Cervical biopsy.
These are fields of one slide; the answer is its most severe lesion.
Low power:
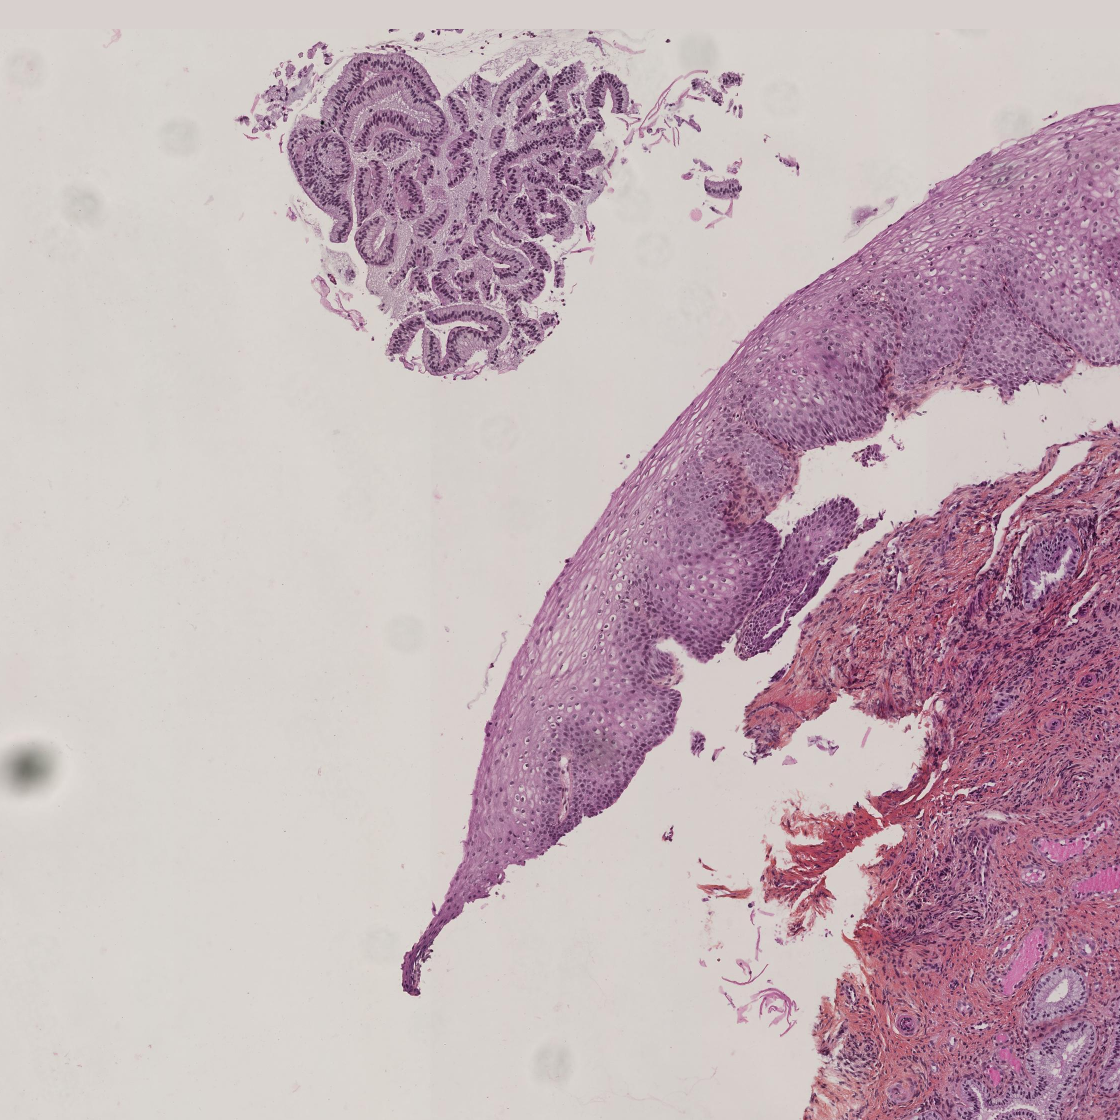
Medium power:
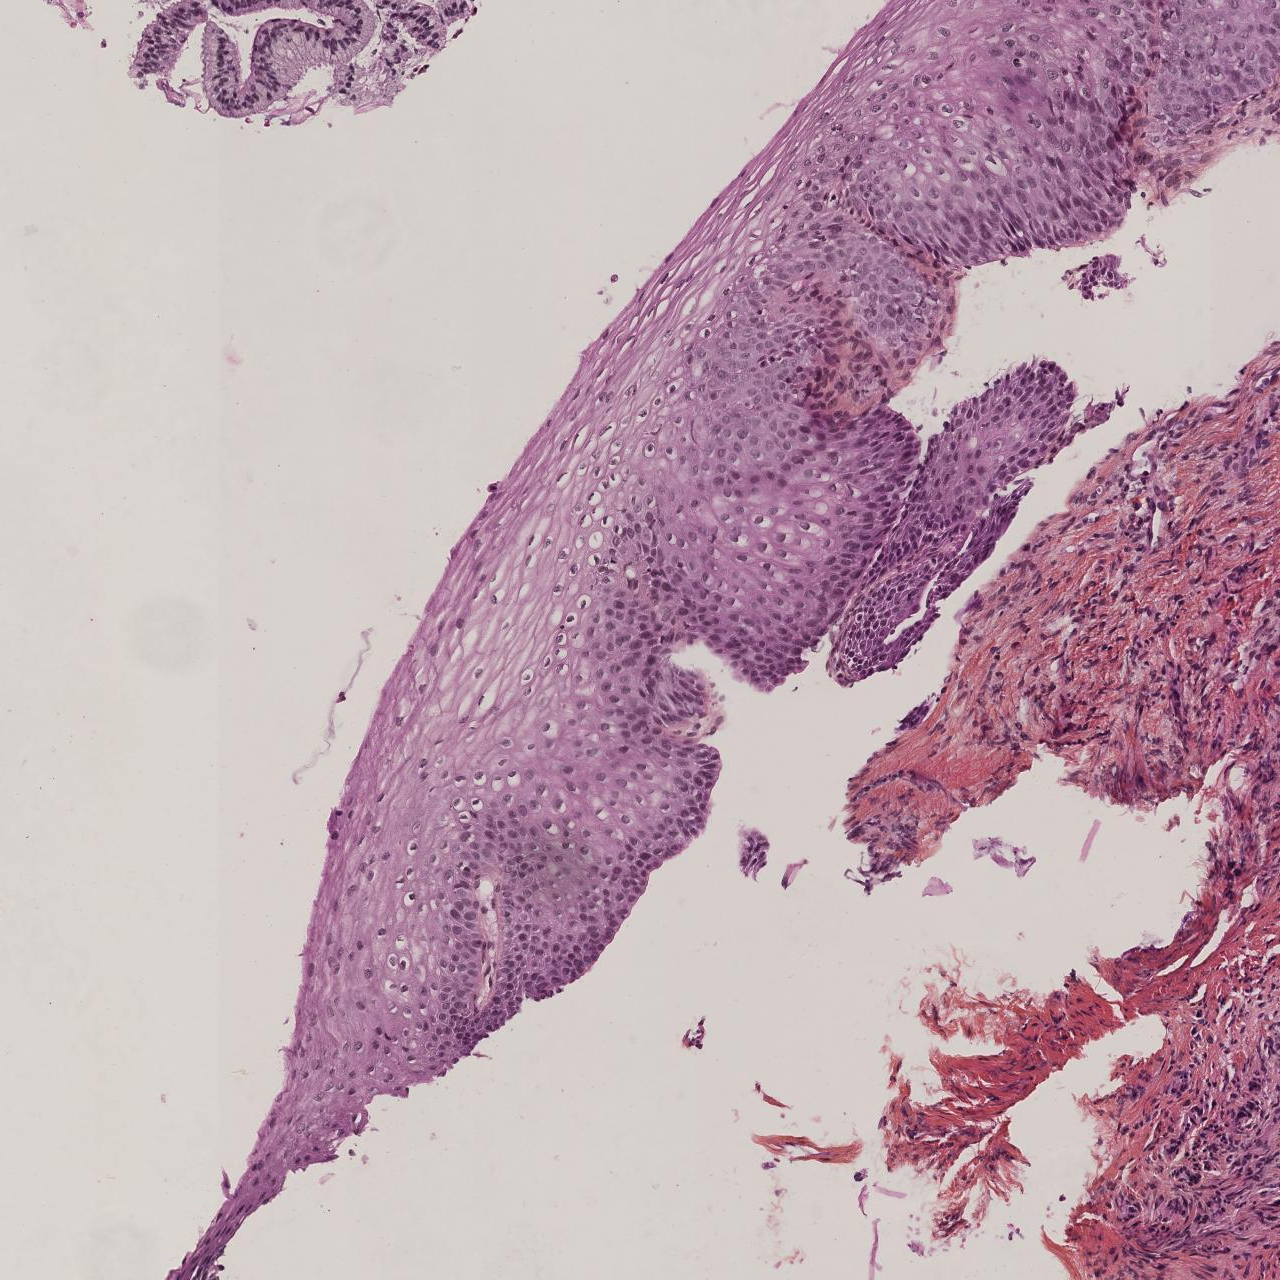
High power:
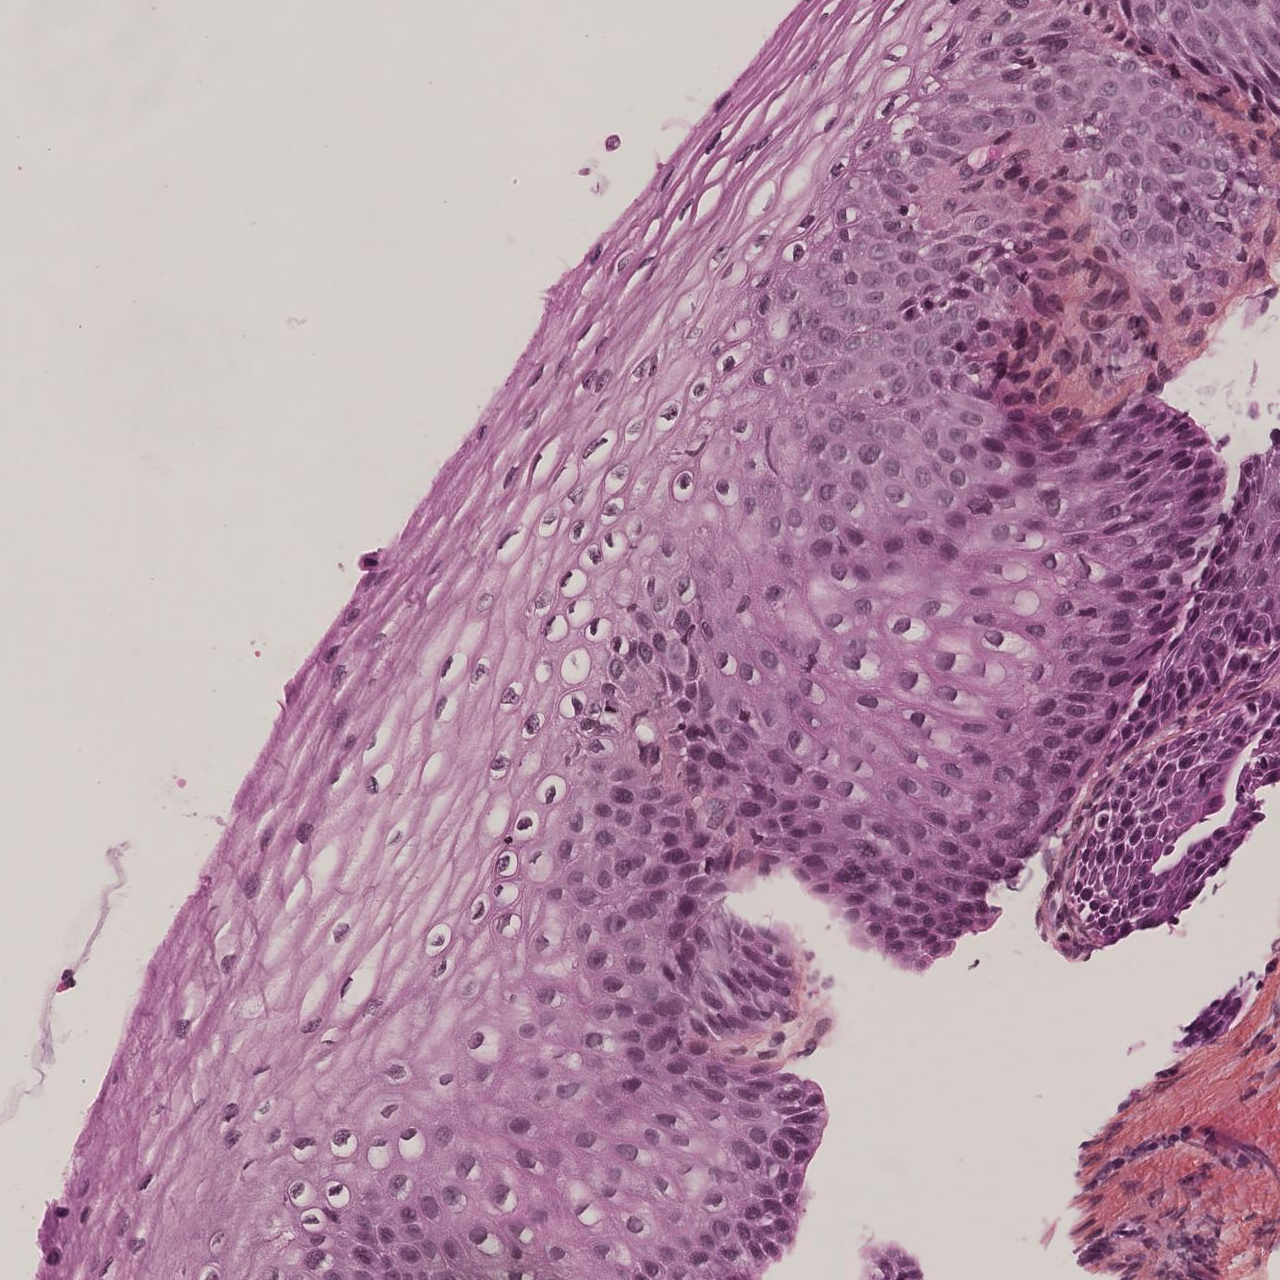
Slide grade: LSIL (low-grade squamous intraepithelial lesion).